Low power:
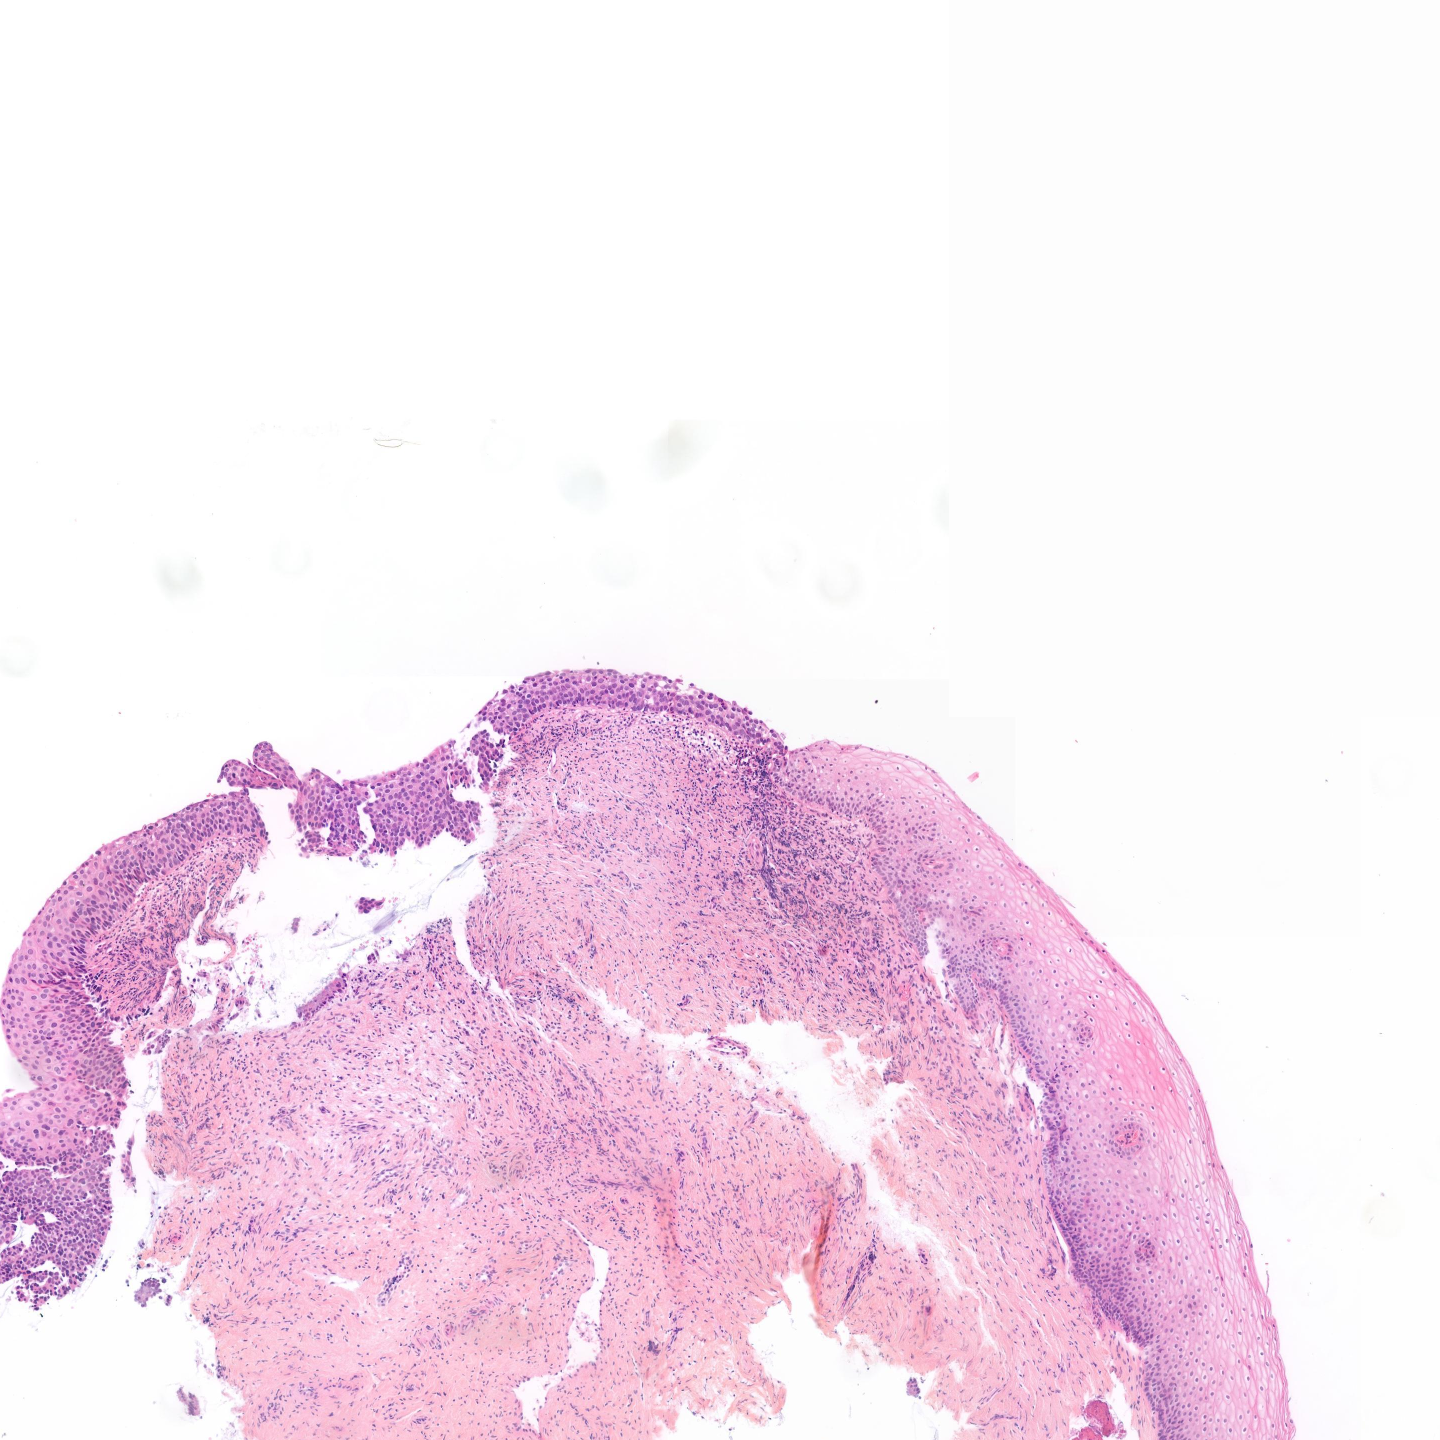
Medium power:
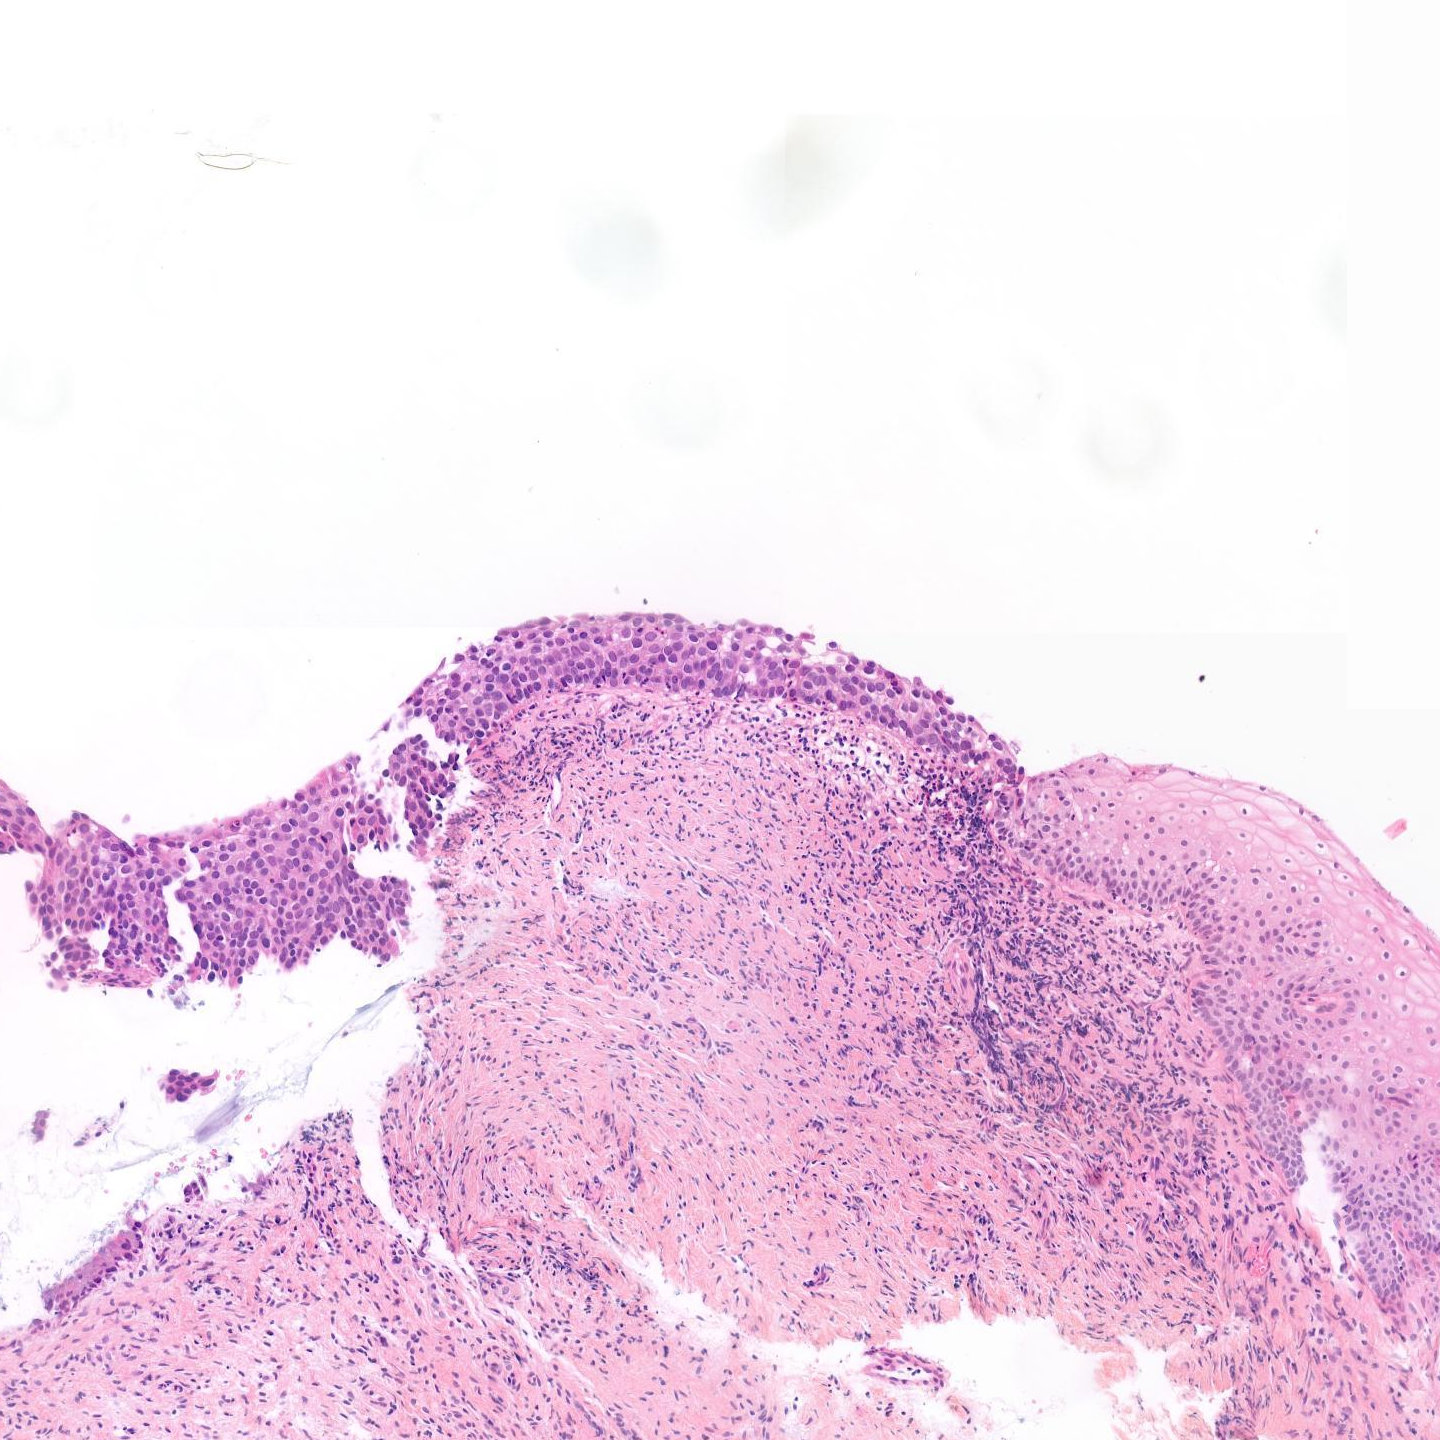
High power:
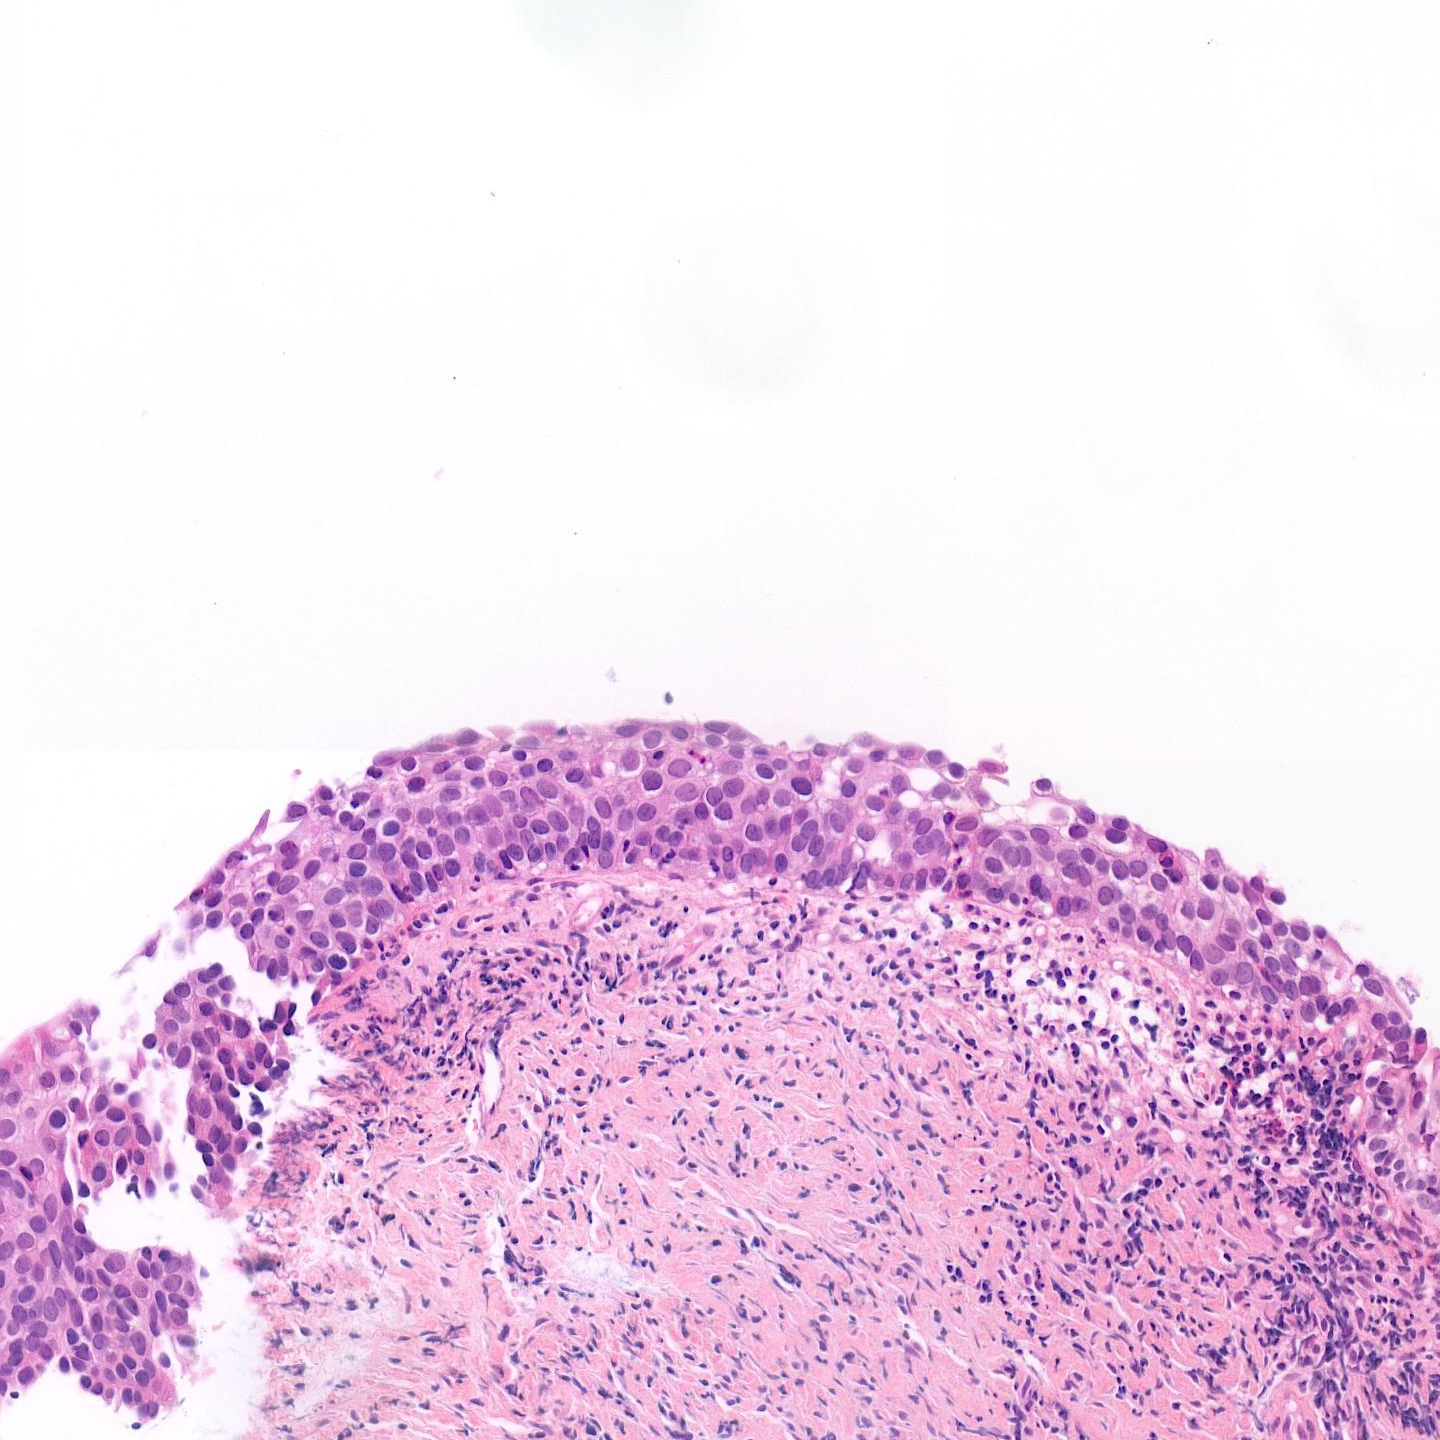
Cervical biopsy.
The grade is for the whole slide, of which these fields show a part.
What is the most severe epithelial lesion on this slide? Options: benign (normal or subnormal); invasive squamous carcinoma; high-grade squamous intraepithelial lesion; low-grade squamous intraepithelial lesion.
High-grade squamous intraepithelial lesion.